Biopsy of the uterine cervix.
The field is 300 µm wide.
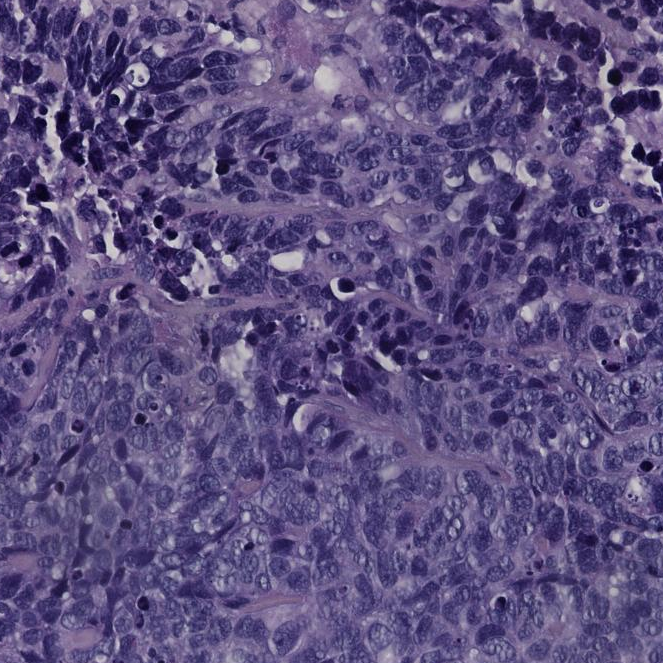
Invasive cancer (squamous carcinoma).